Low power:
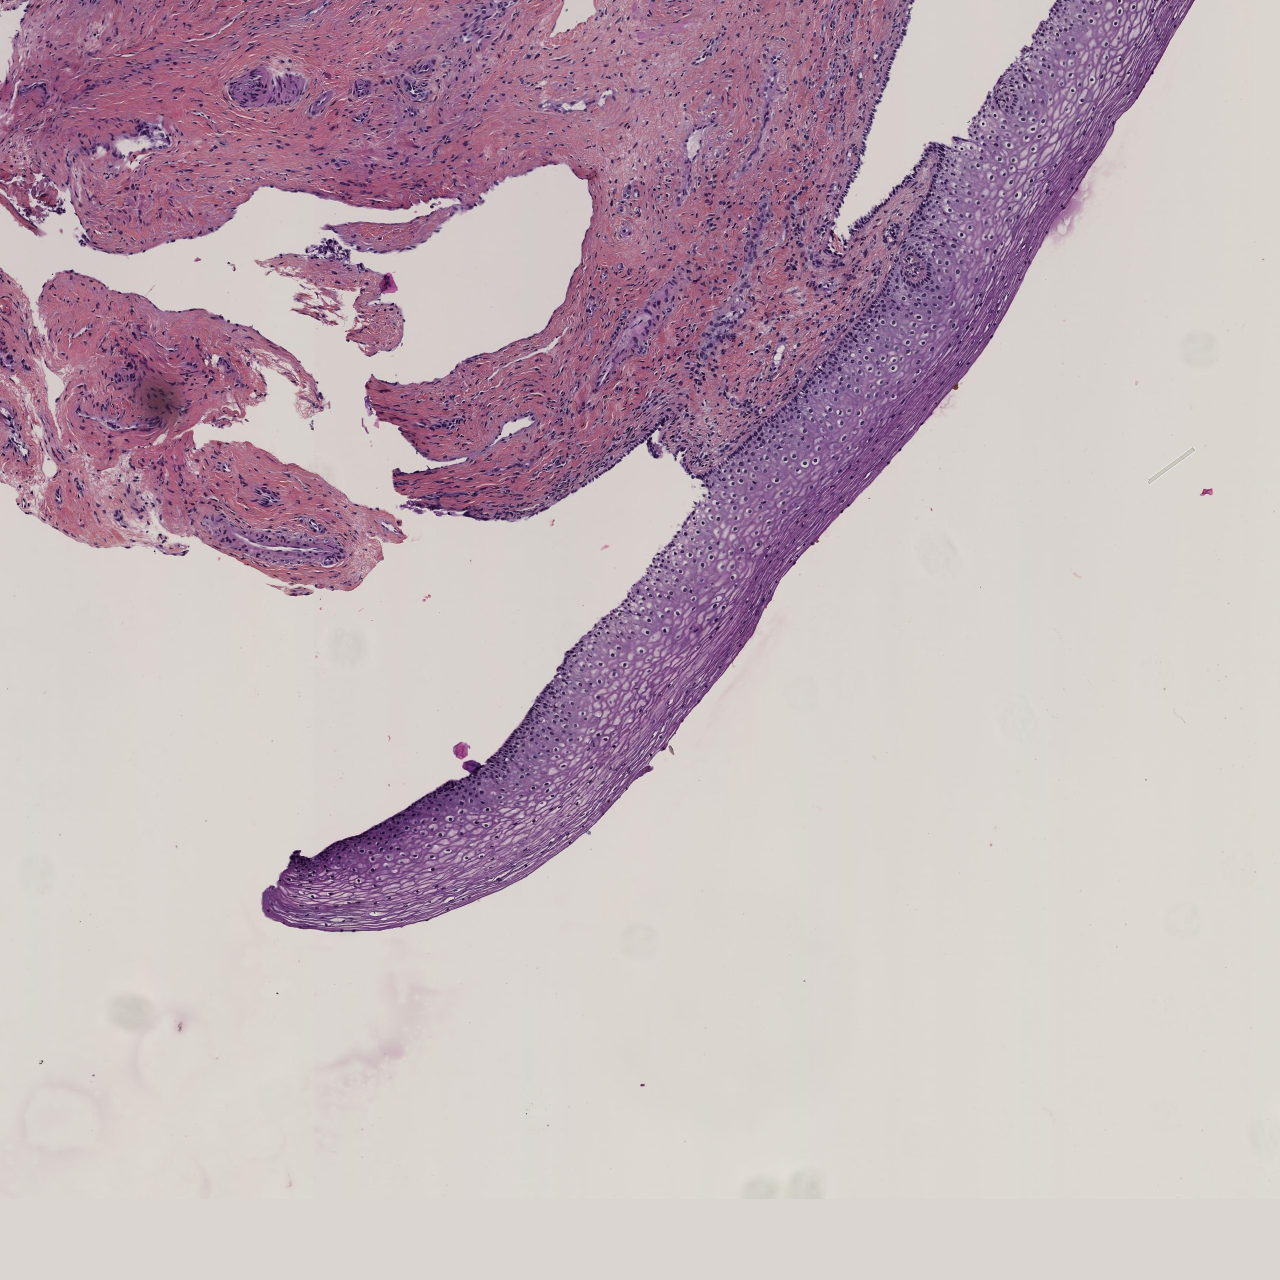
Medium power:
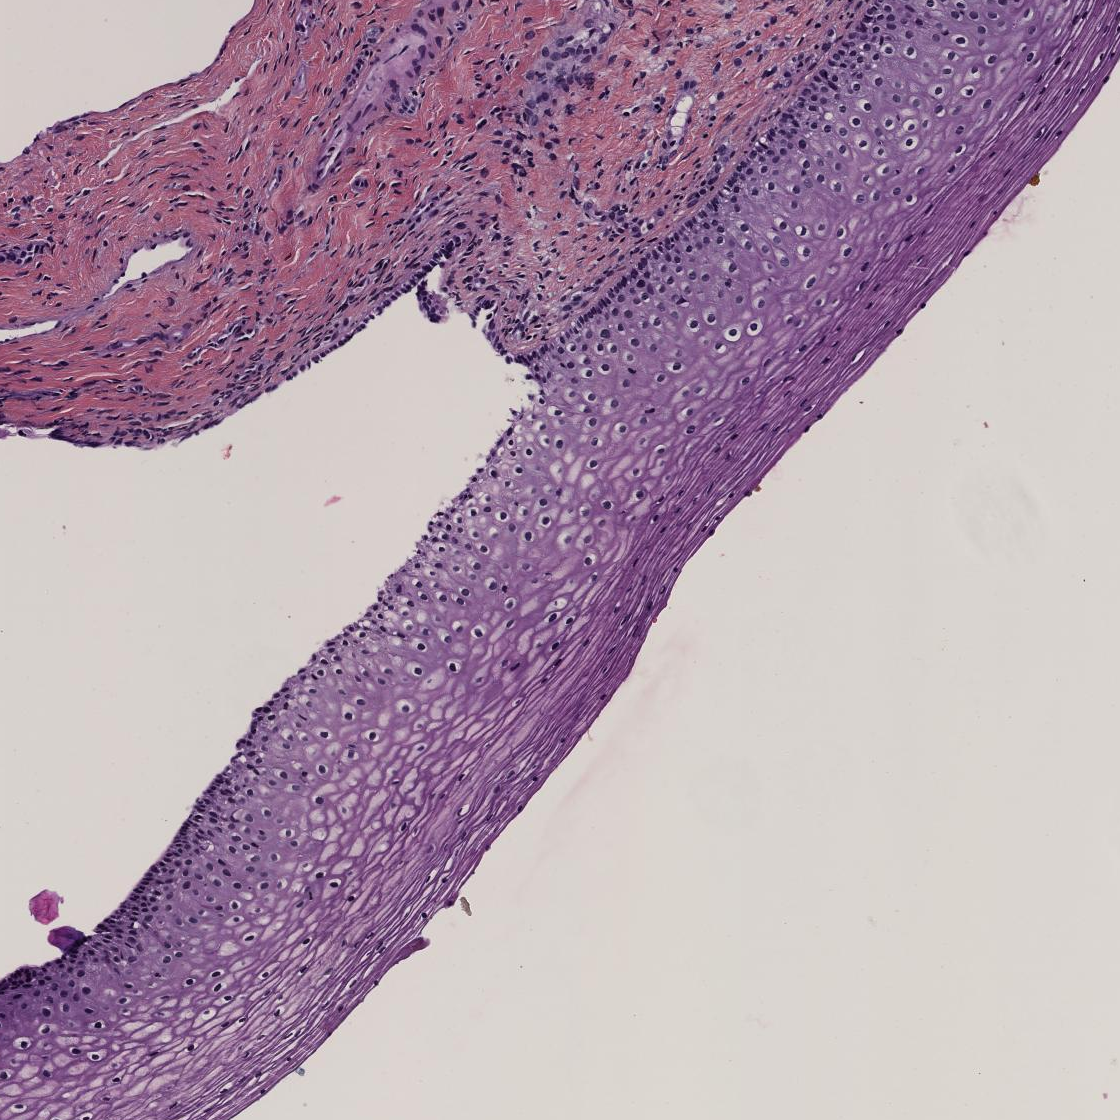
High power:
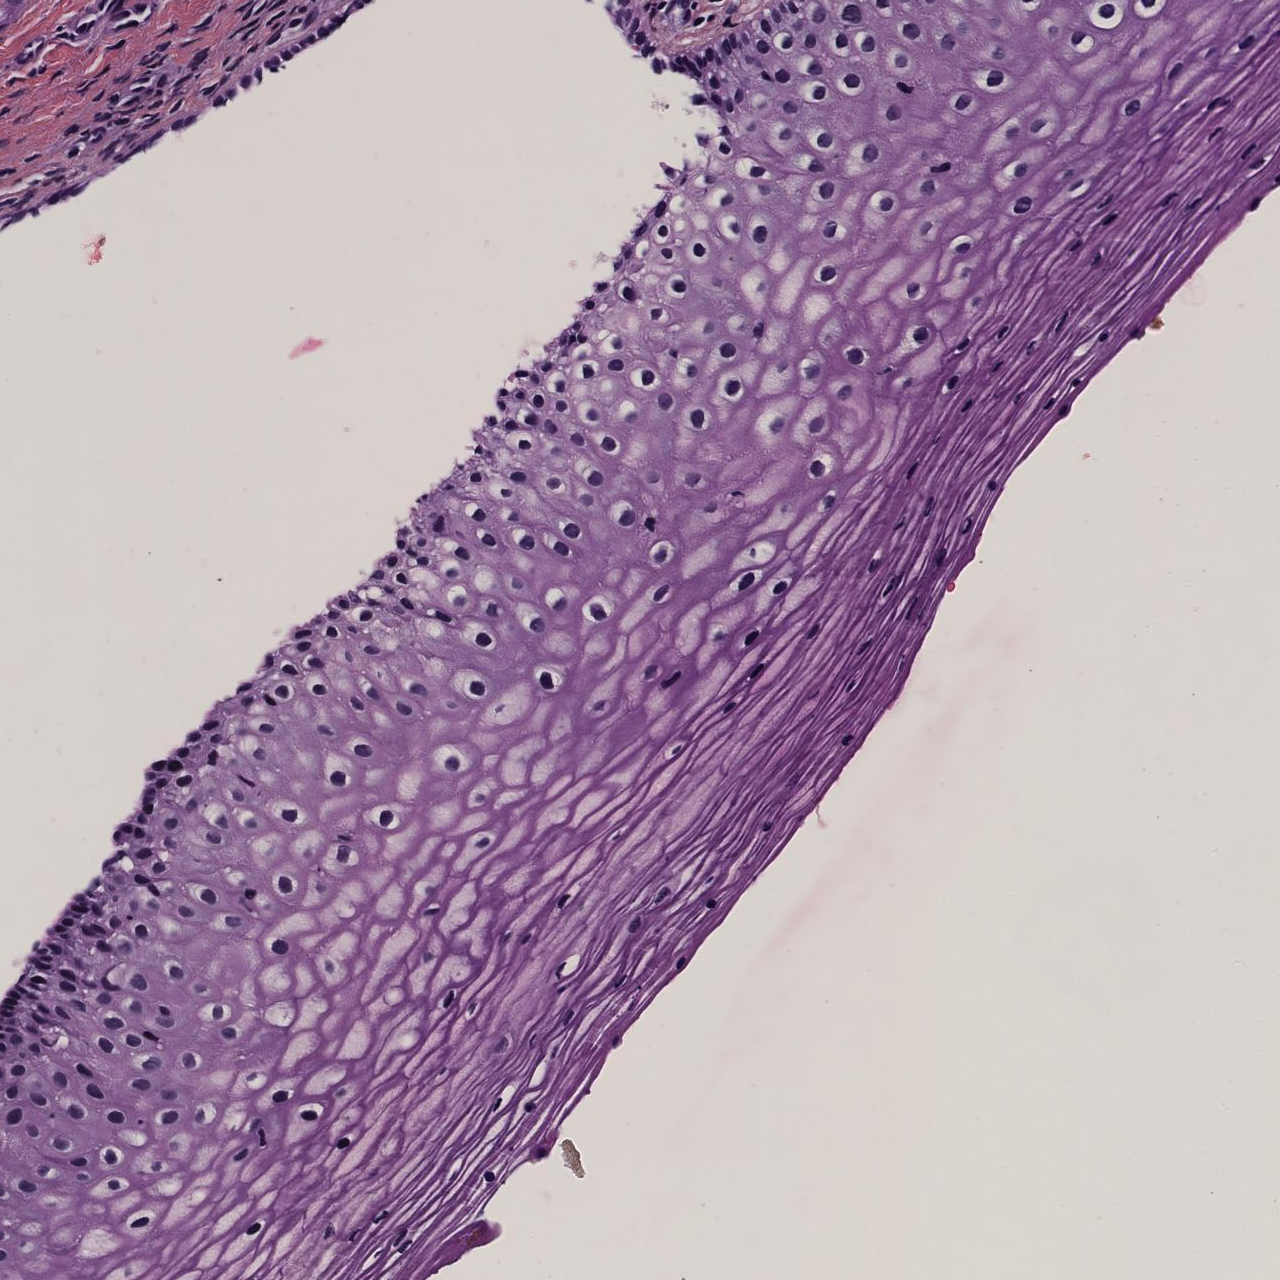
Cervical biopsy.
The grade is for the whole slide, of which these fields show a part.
Slide grade: benign (normal or subnormal).